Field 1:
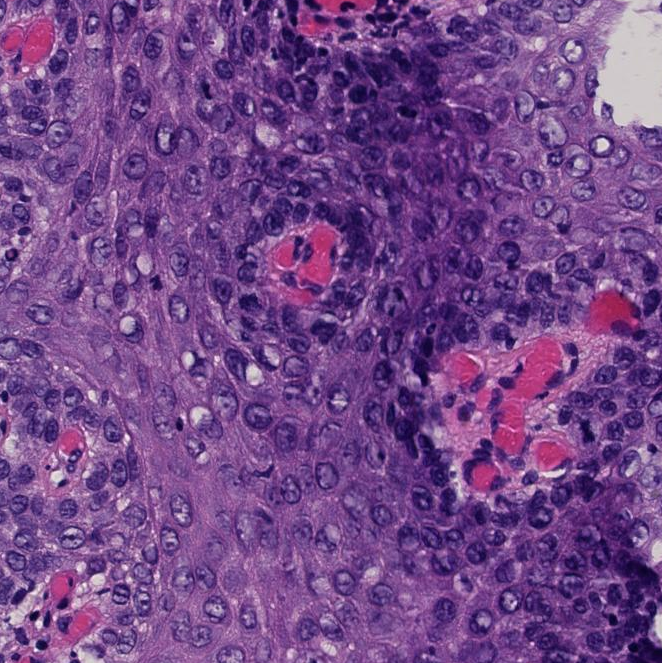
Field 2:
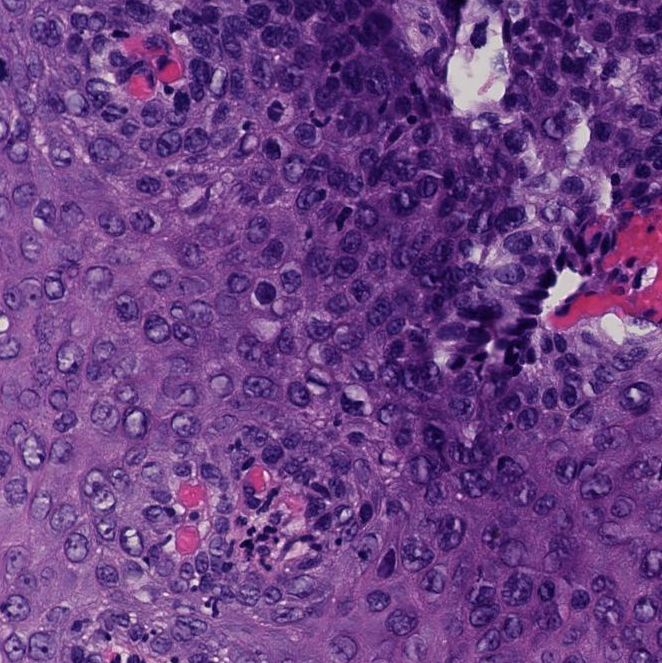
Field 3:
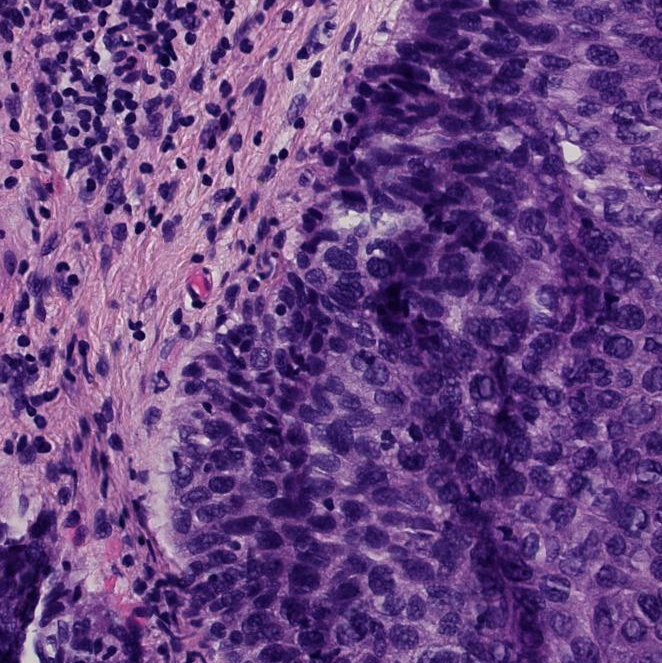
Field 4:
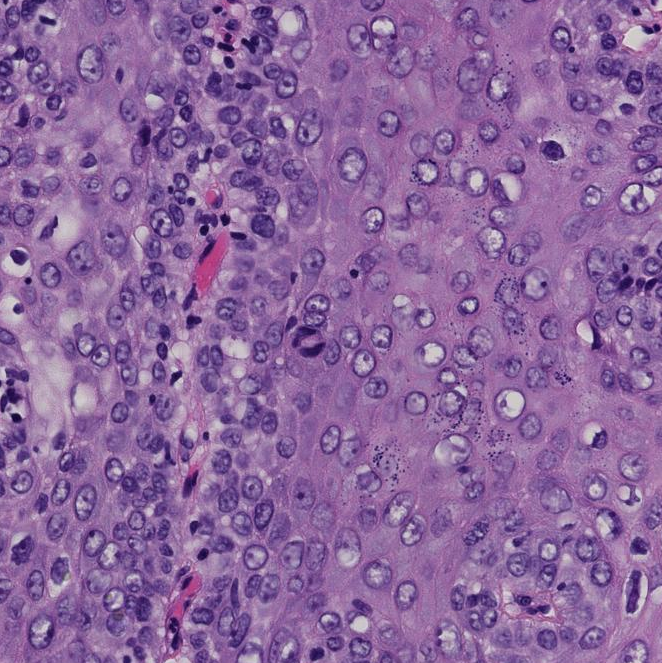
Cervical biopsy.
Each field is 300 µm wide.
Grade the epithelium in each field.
Field 1: high-grade squamous intraepithelial lesion.
Field 2: high-grade squamous intraepithelial lesion.
Field 3: high-grade squamous intraepithelial lesion.
Field 4: high-grade squamous intraepithelial lesion.